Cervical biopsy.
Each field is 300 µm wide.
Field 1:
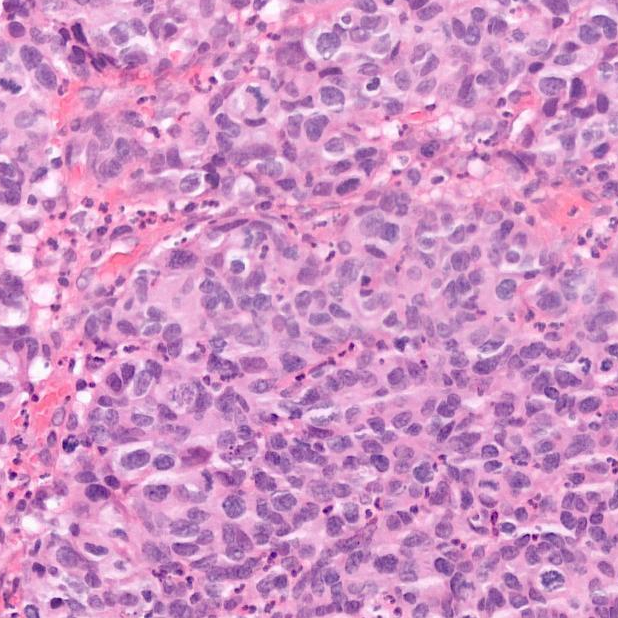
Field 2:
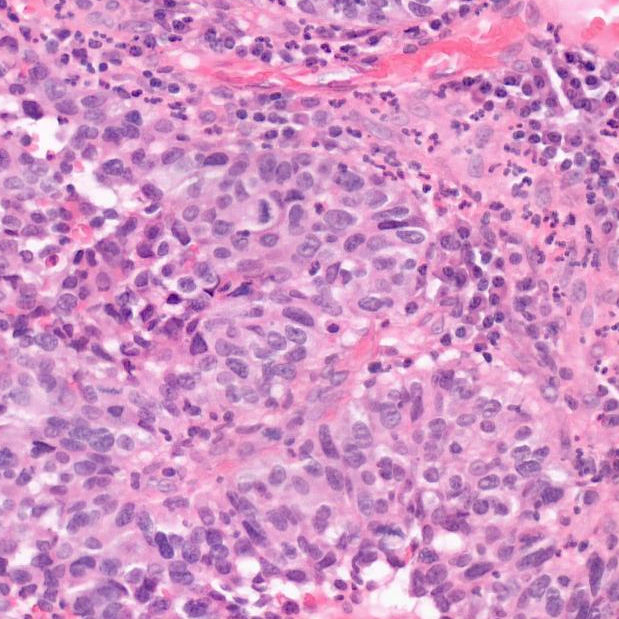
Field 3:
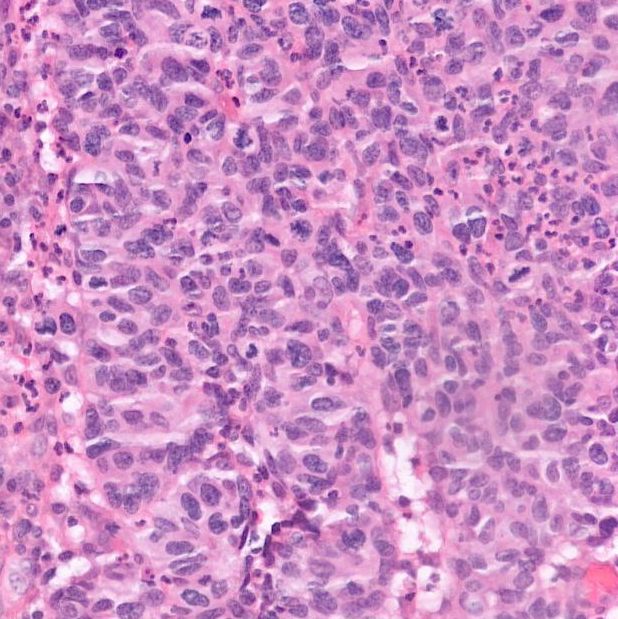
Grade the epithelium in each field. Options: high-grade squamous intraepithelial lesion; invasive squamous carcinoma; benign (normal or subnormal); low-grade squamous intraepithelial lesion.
Field 1: invasive squamous carcinoma.
Field 2: invasive squamous carcinoma.
Field 3: invasive squamous carcinoma.